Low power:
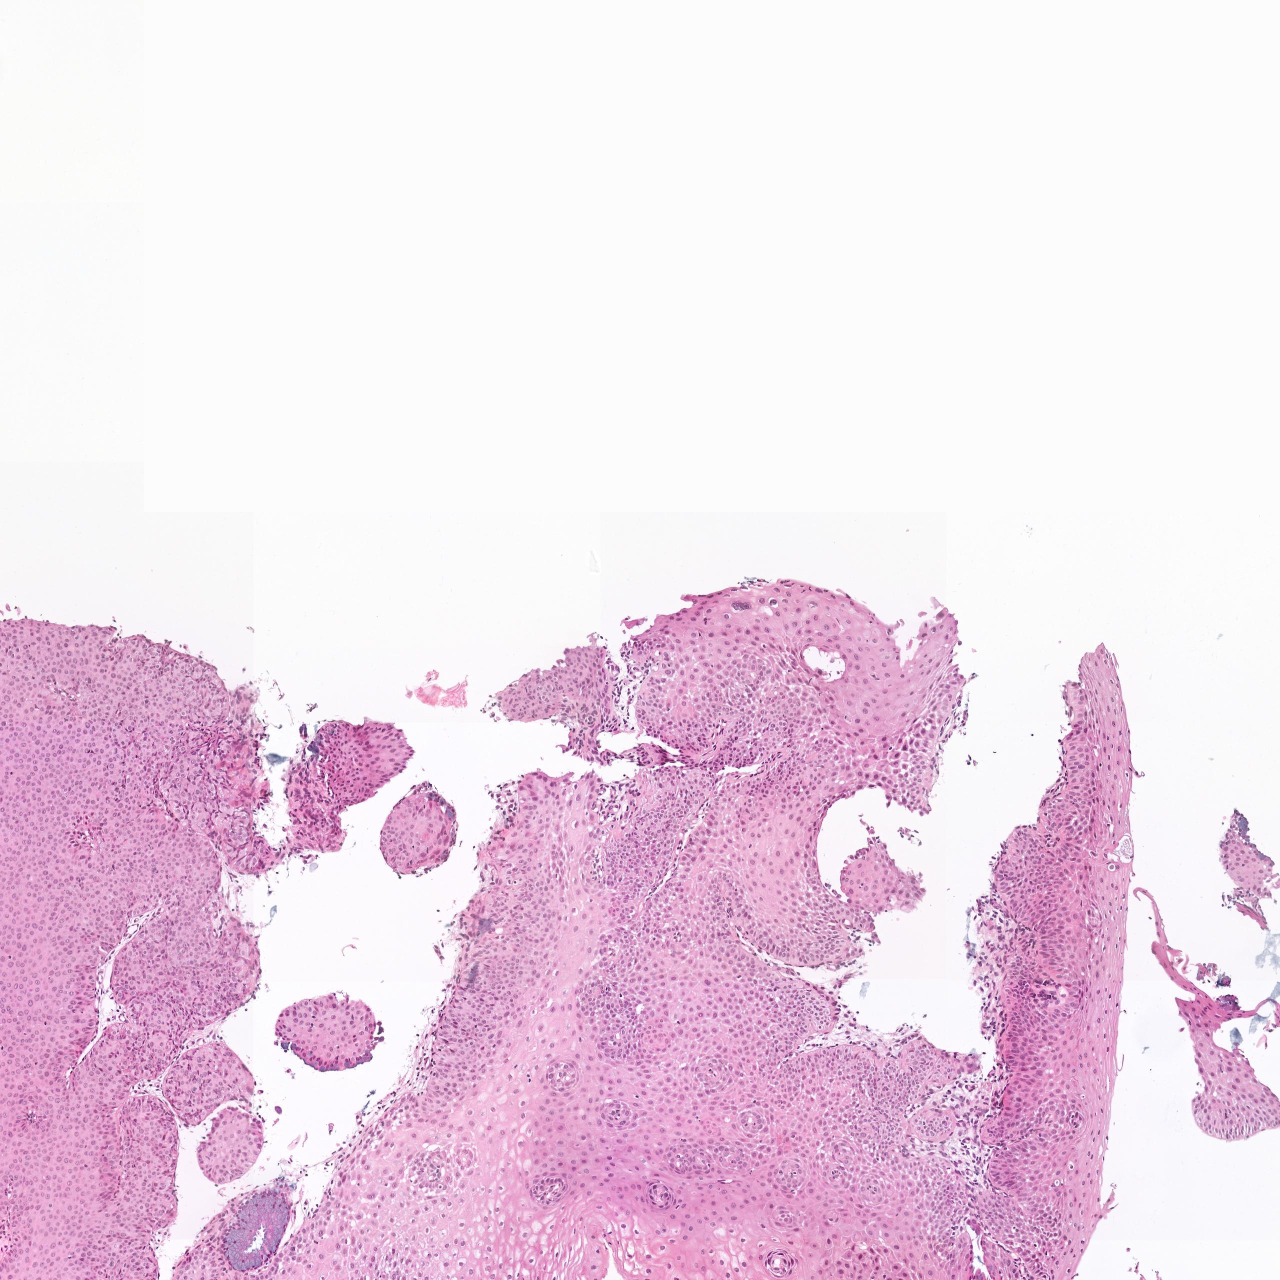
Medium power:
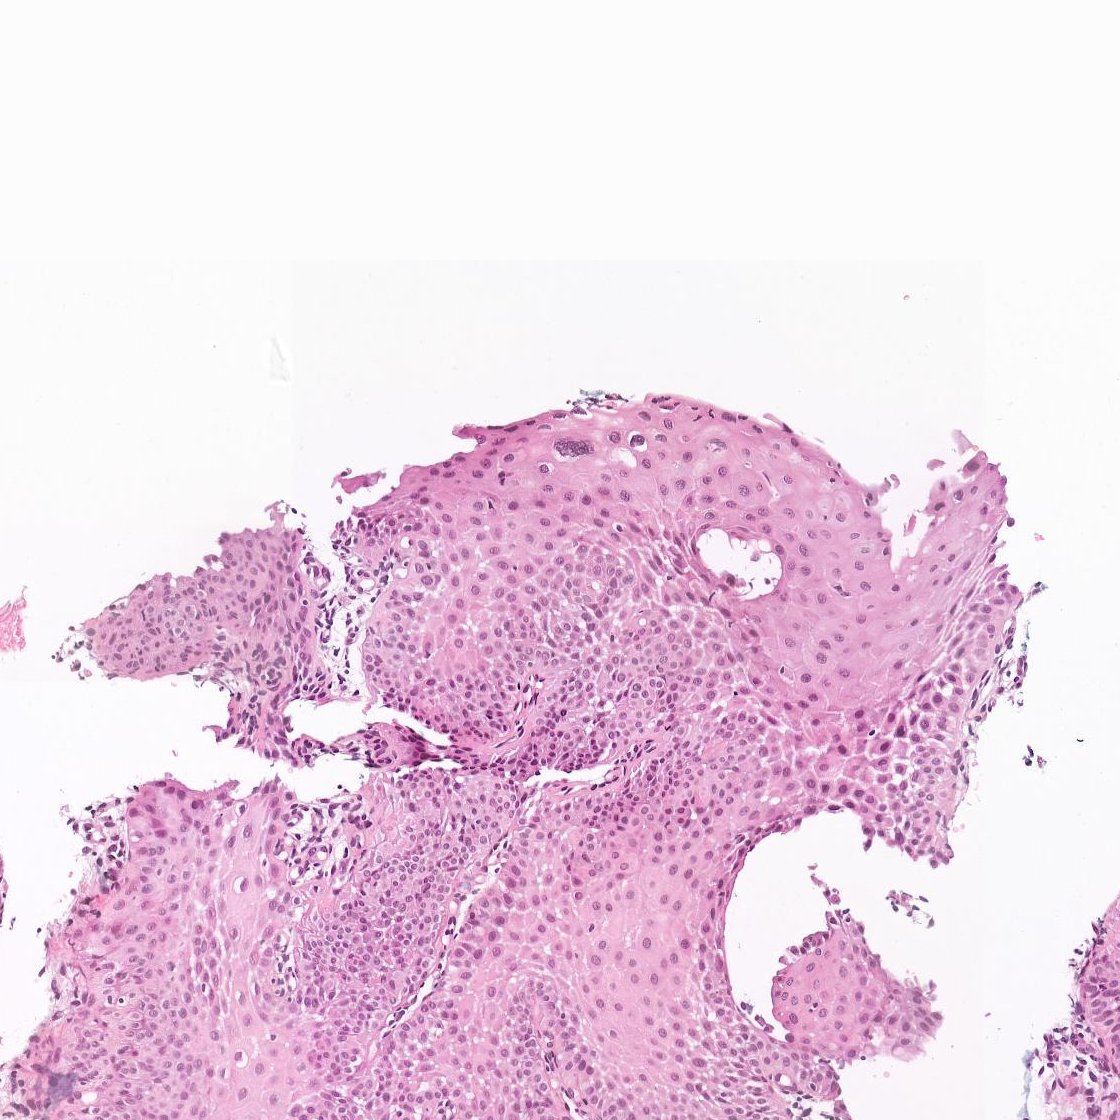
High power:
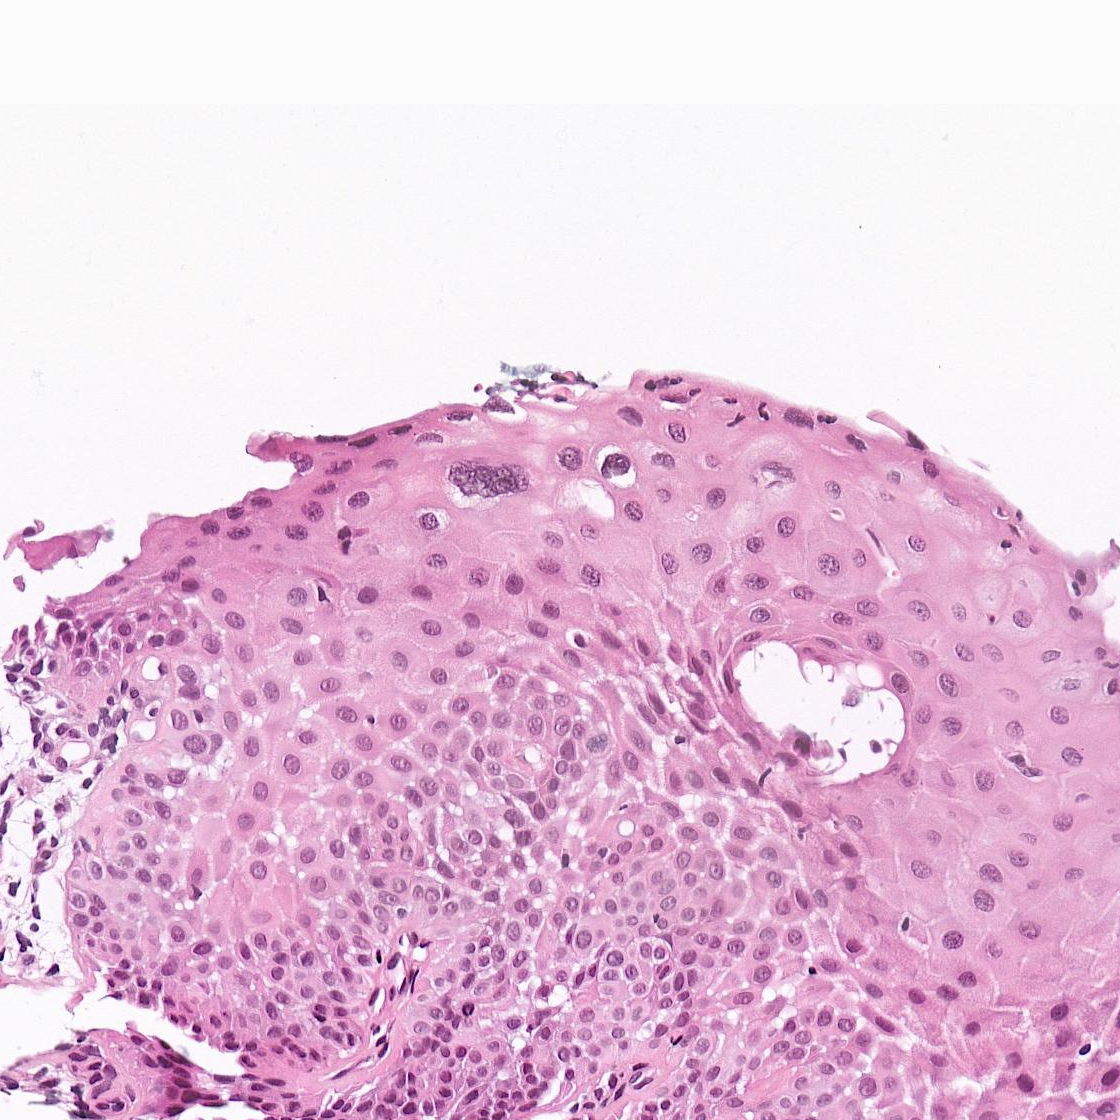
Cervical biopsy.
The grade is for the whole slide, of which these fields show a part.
LSIL (low-grade squamous intraepithelial lesion).